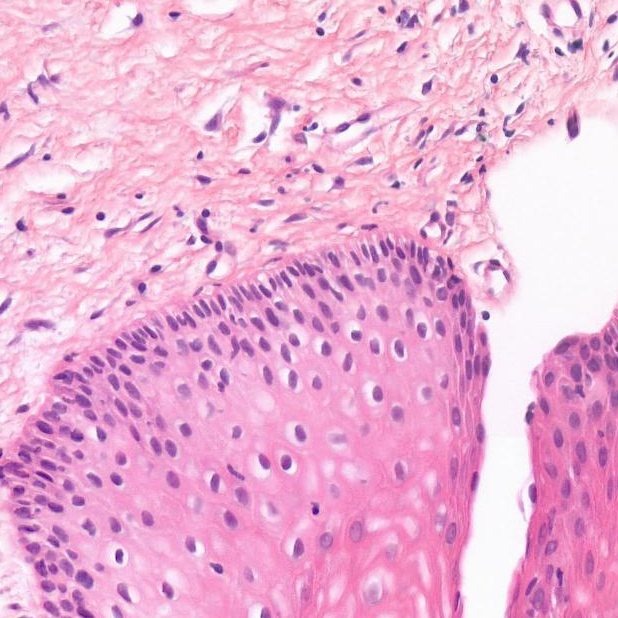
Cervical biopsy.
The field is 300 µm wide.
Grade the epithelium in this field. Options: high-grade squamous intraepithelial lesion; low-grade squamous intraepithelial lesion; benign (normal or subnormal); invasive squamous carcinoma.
Benign (normal or subnormal).